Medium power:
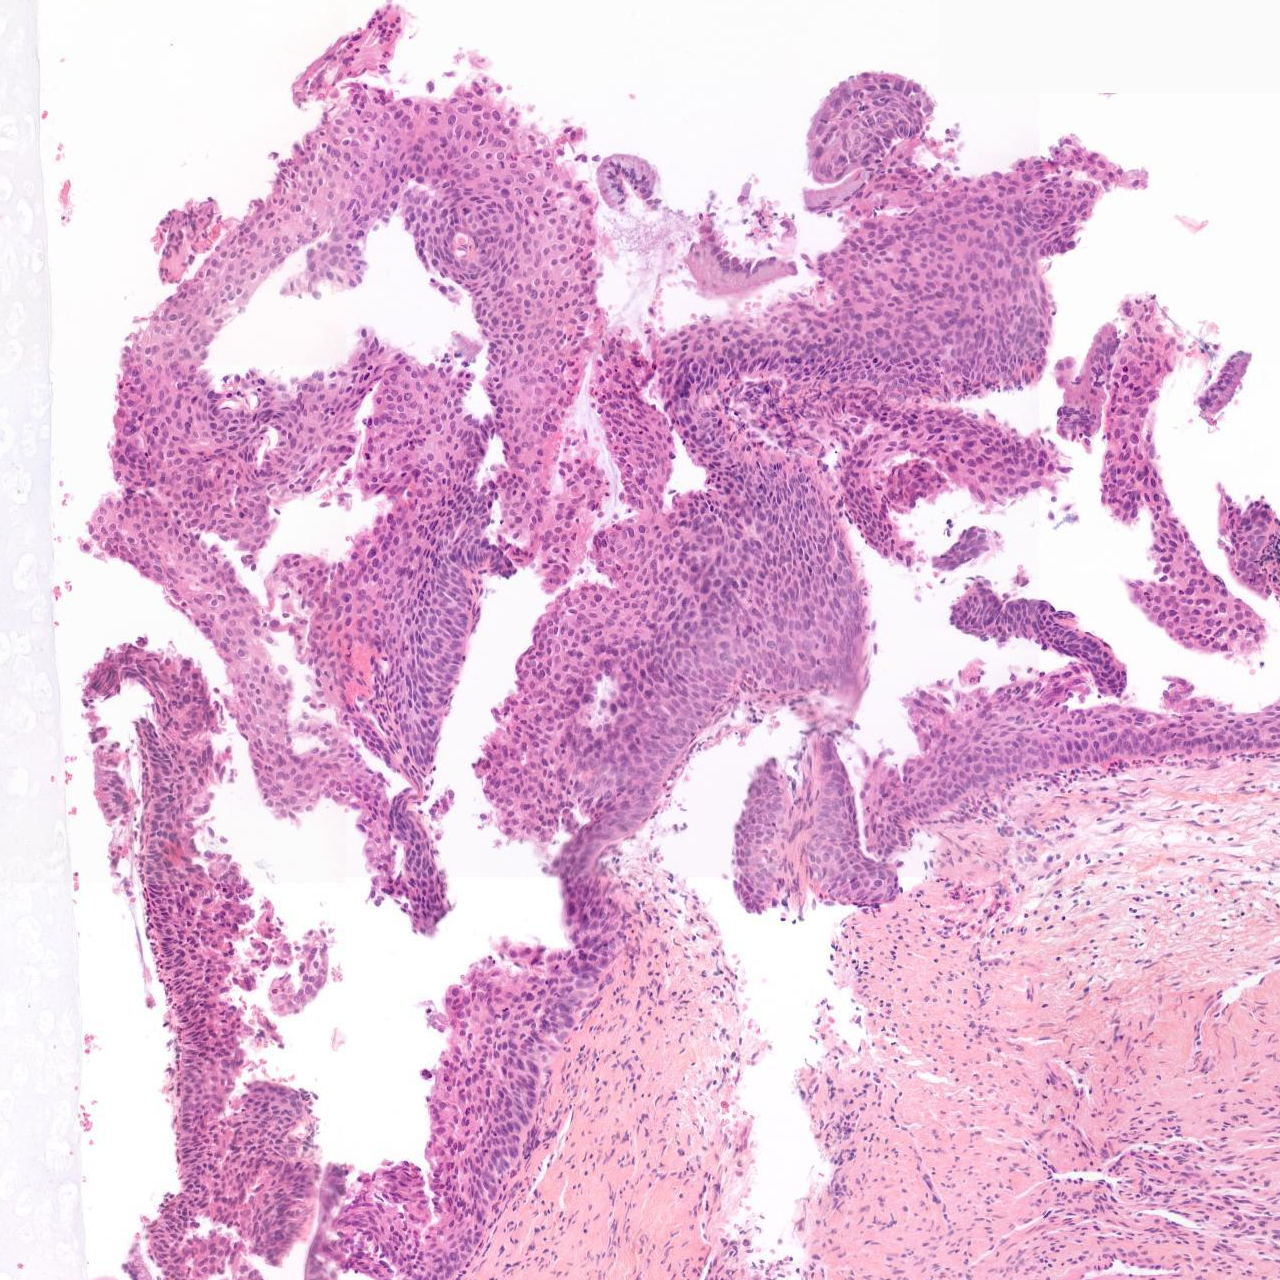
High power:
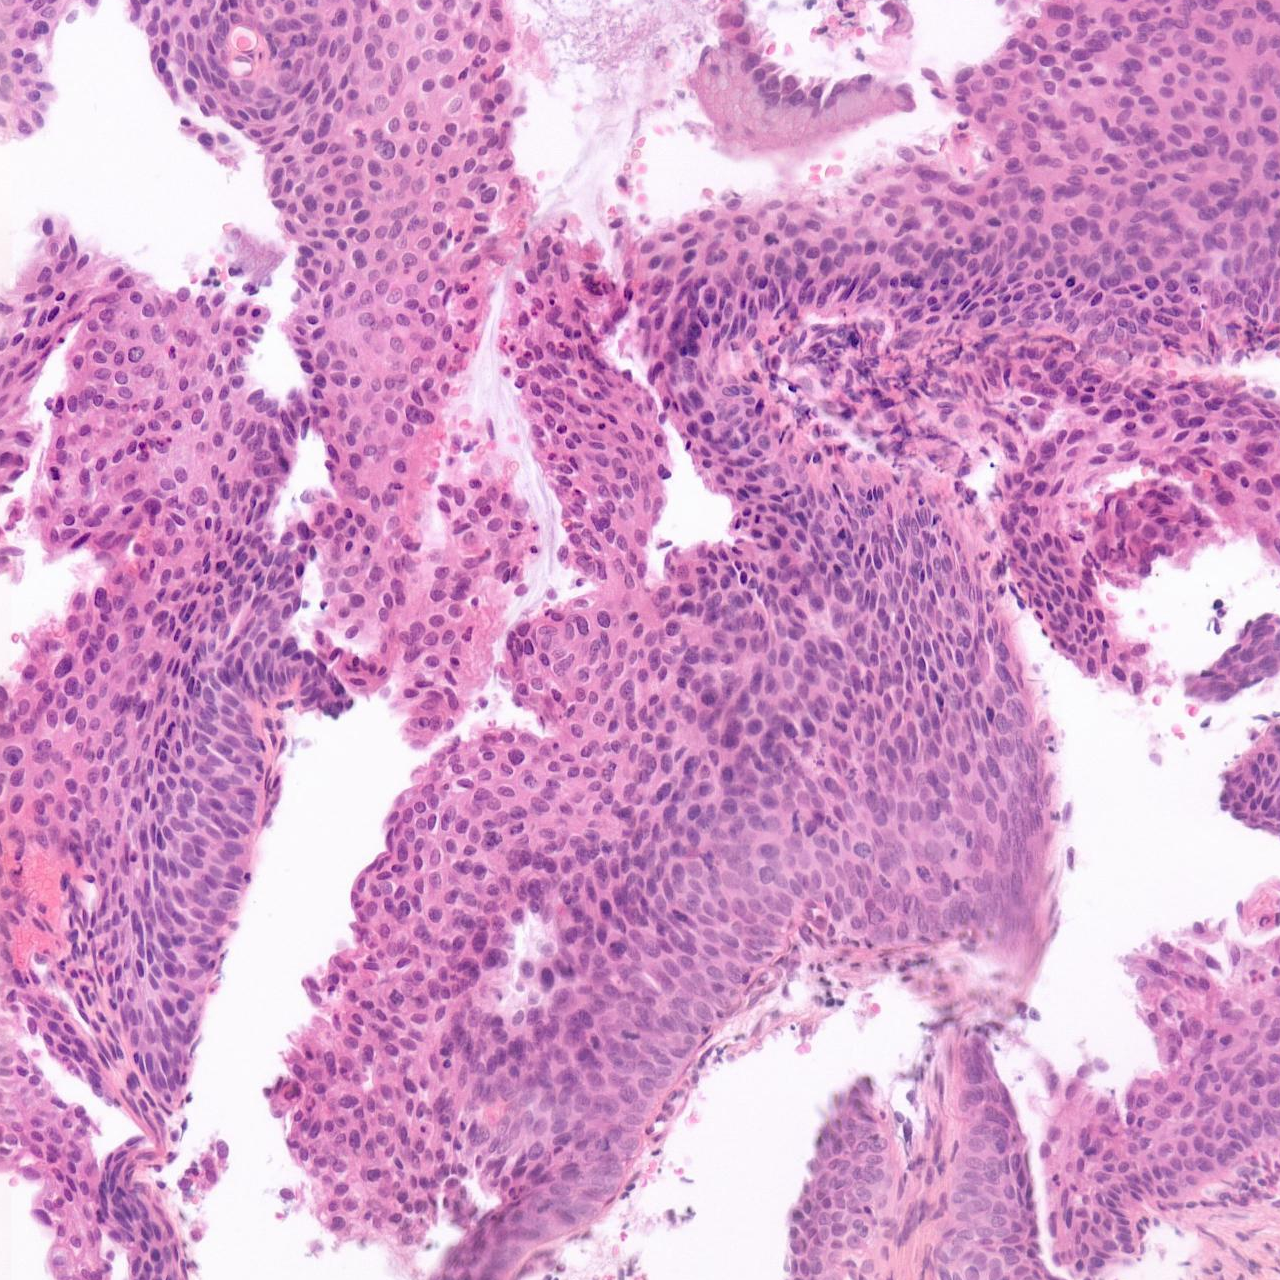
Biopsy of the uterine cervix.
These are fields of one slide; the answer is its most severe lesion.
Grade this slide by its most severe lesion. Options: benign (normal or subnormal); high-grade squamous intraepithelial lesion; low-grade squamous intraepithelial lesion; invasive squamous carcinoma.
High-grade squamous intraepithelial lesion.